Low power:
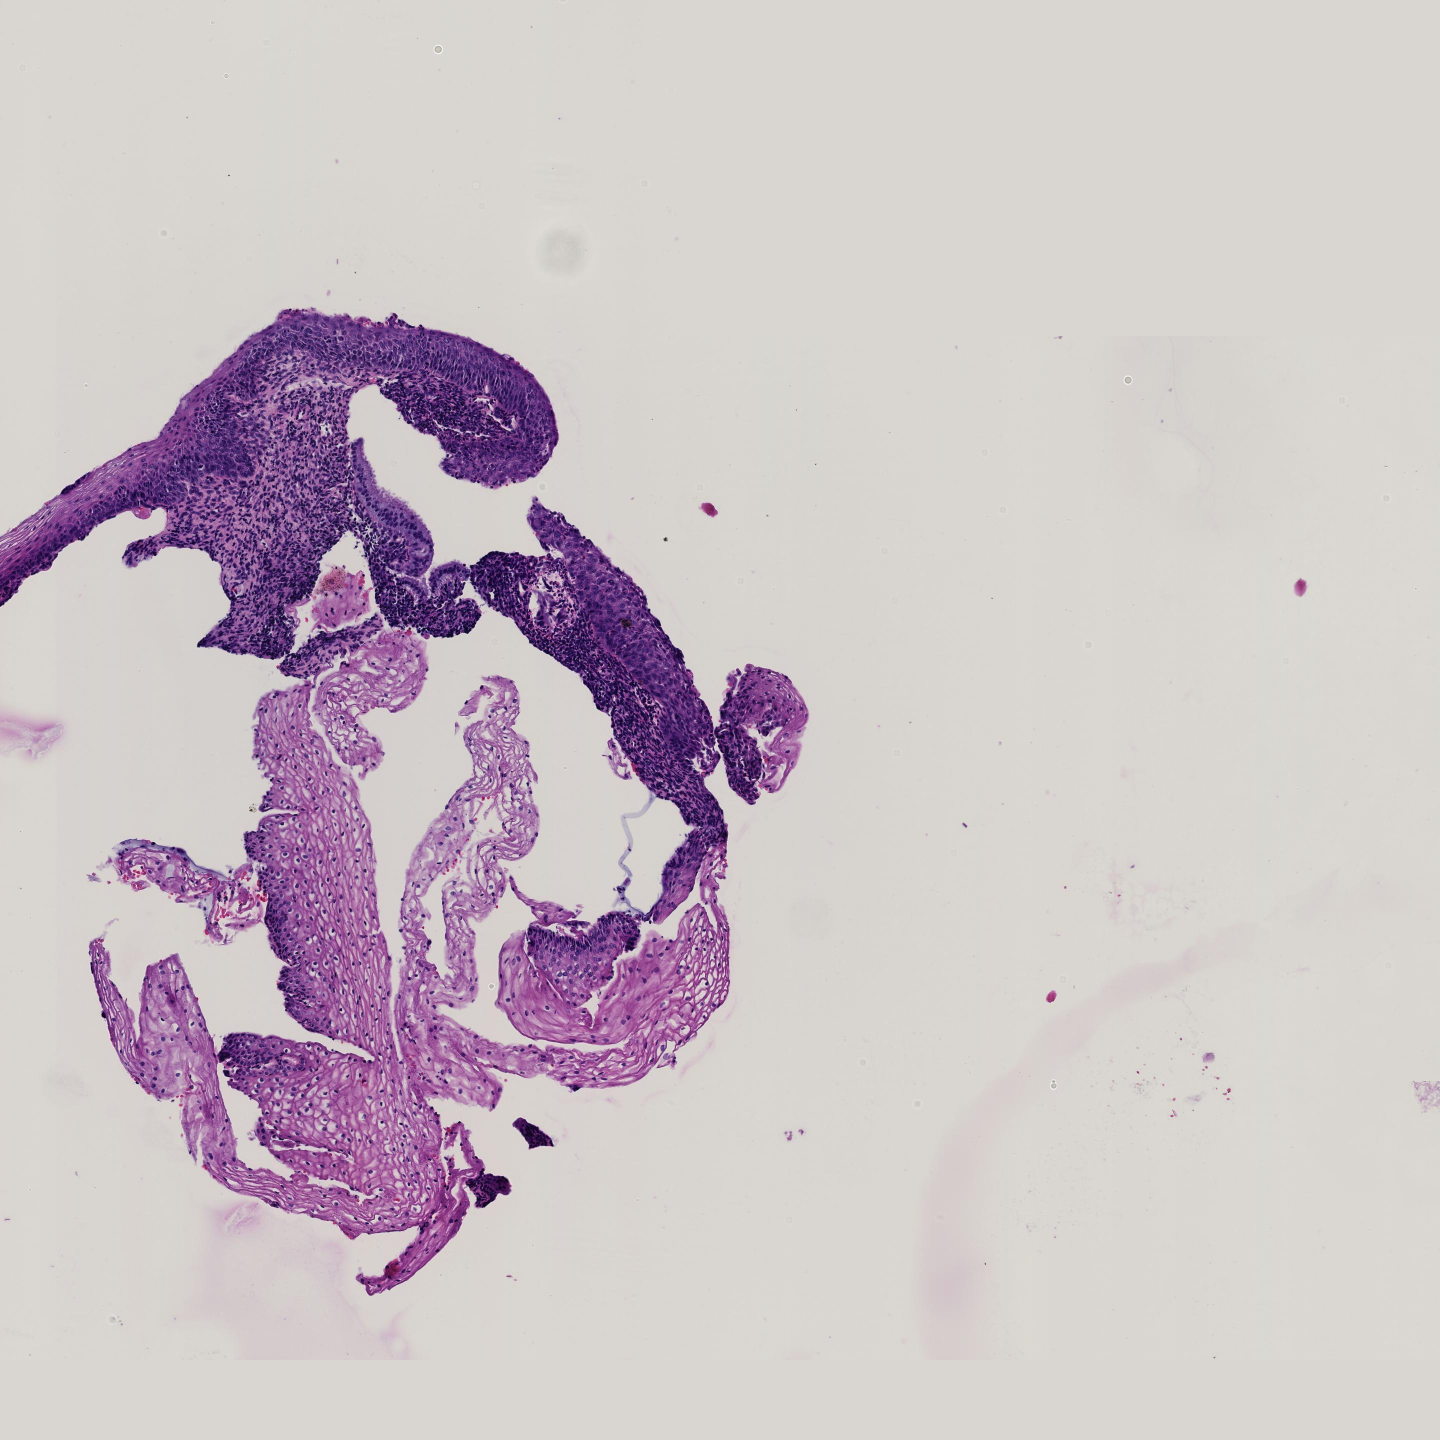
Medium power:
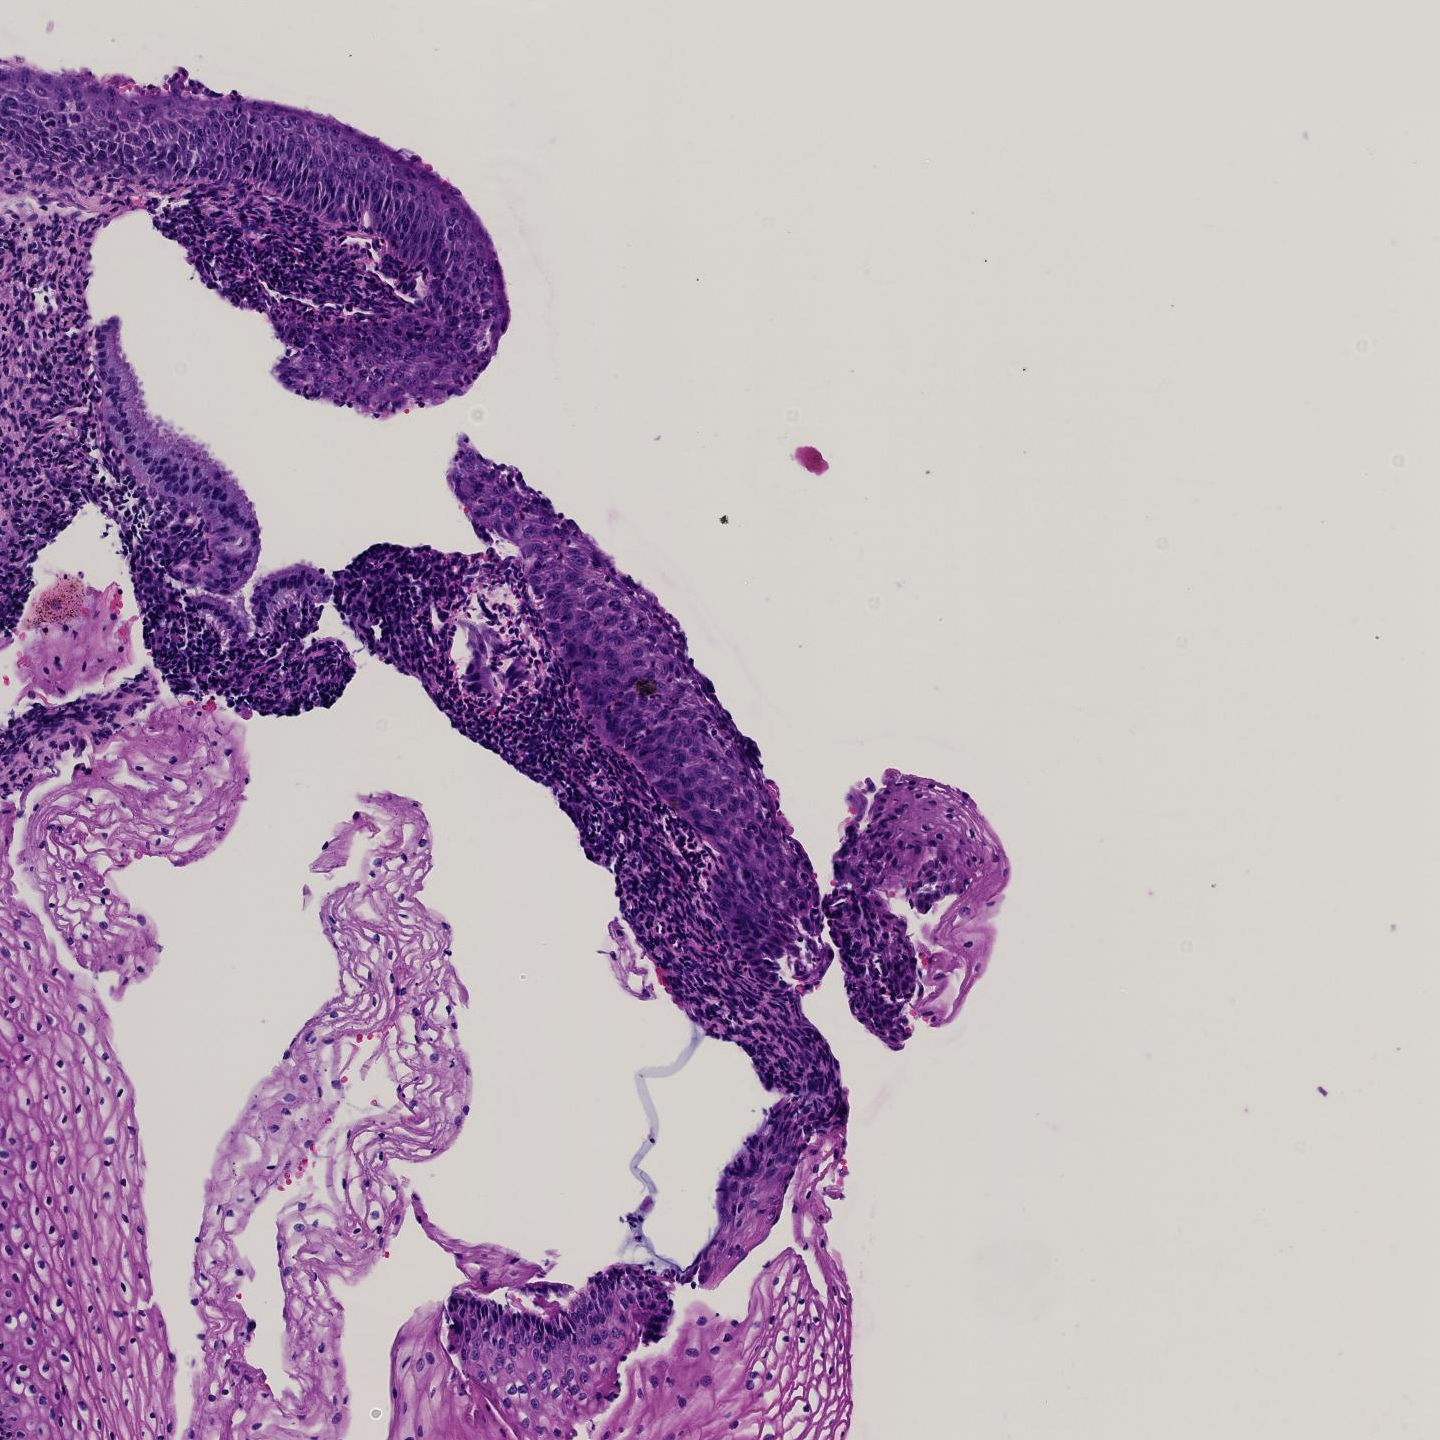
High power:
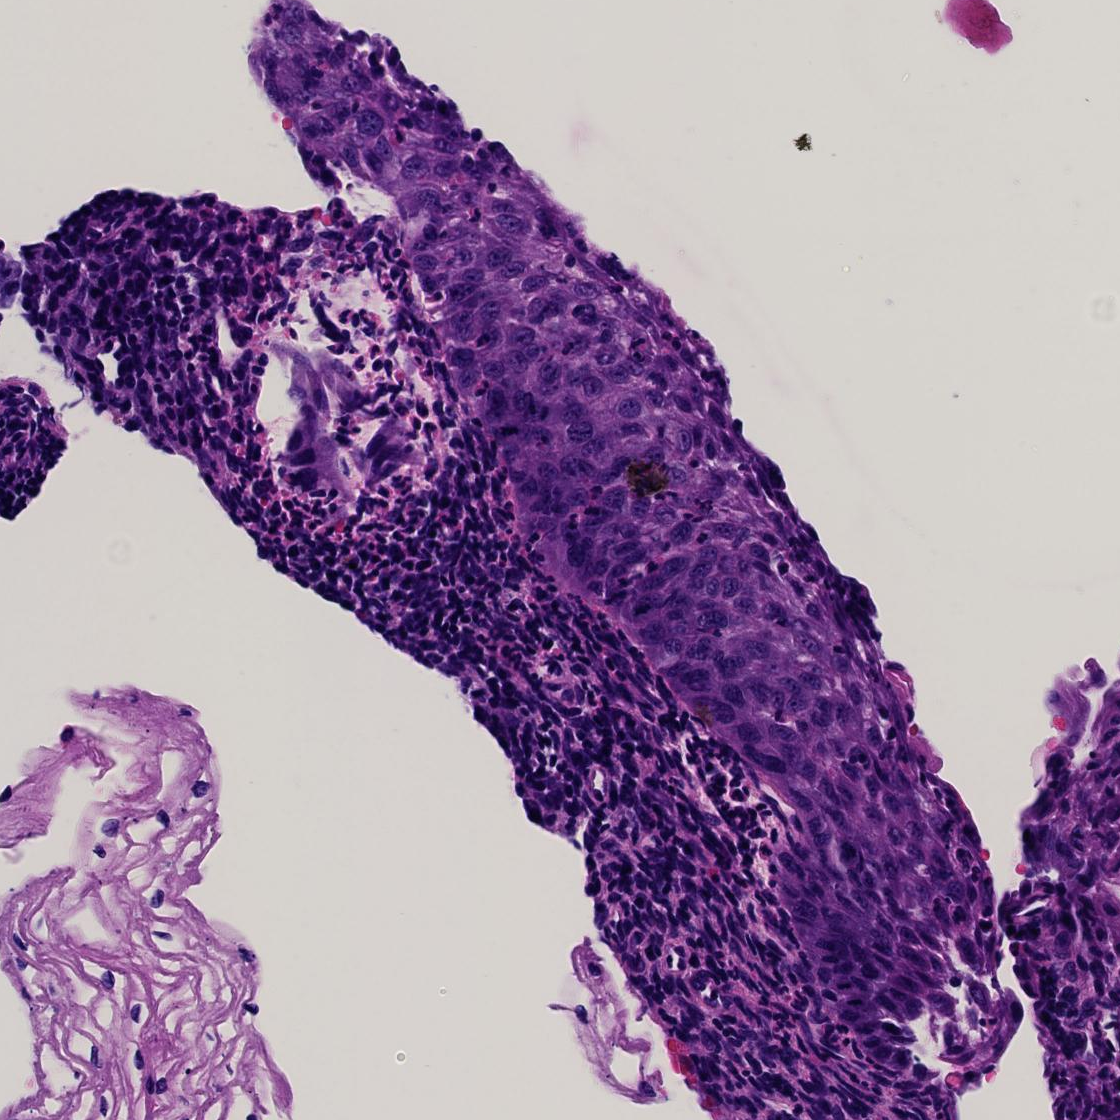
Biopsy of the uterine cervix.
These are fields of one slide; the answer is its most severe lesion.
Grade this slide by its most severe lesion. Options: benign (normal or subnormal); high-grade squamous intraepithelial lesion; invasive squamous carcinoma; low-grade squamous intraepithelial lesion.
High-grade squamous intraepithelial lesion.